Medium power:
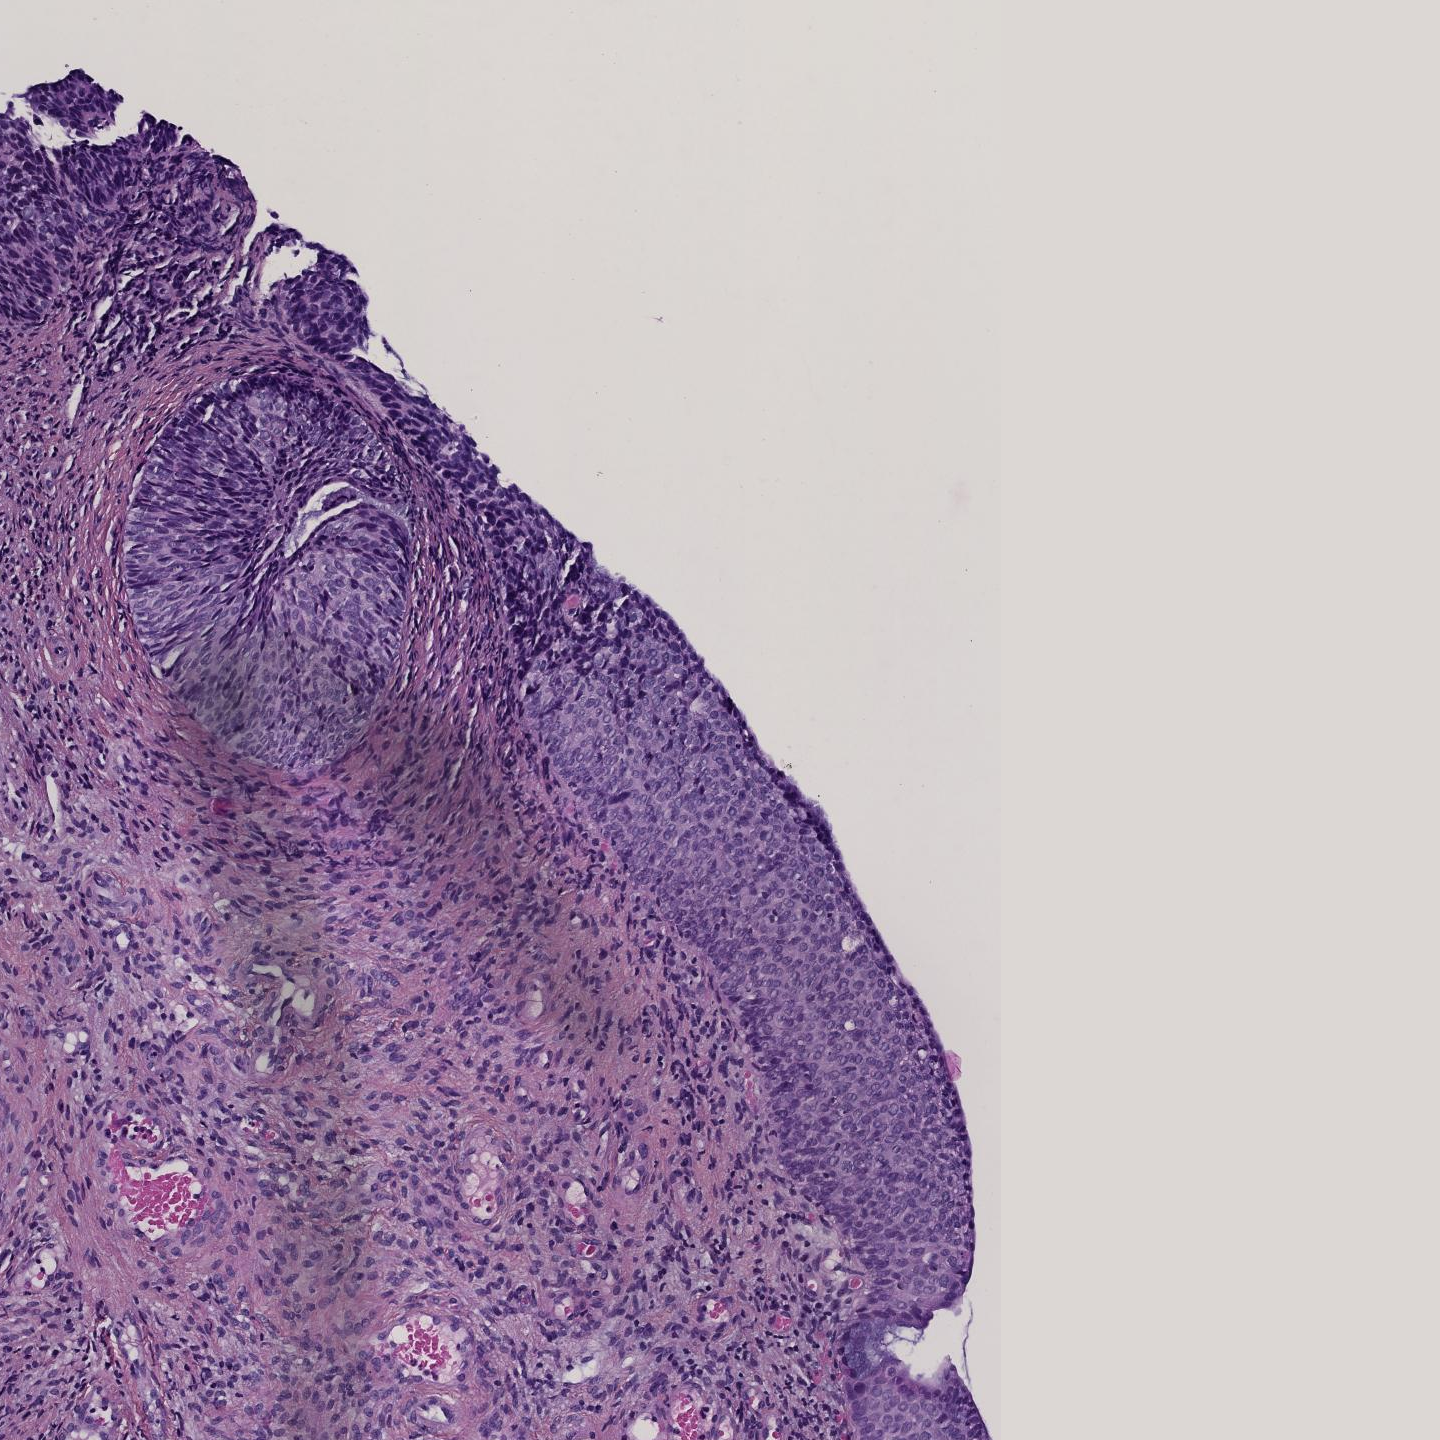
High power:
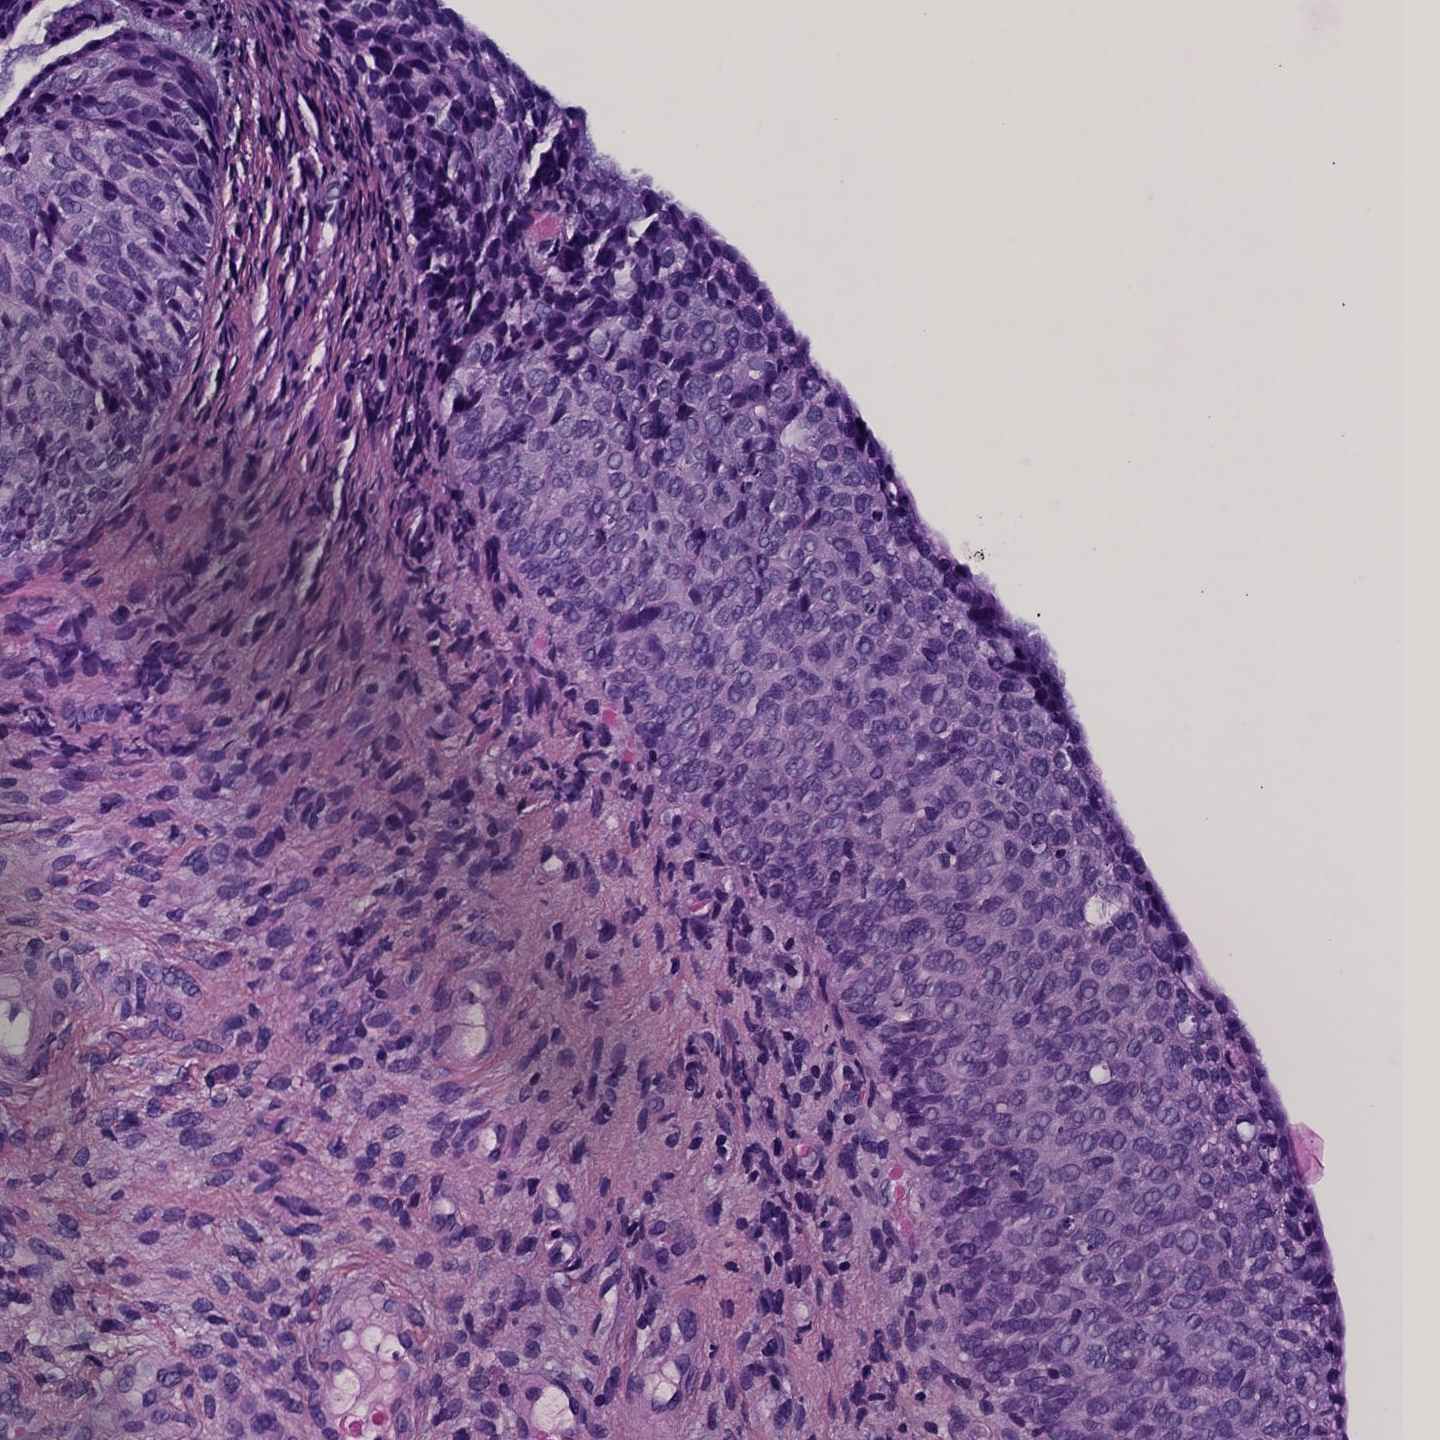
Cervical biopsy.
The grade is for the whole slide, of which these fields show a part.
Most severe finding on the slide: HSIL (high-grade squamous intraepithelial lesion).